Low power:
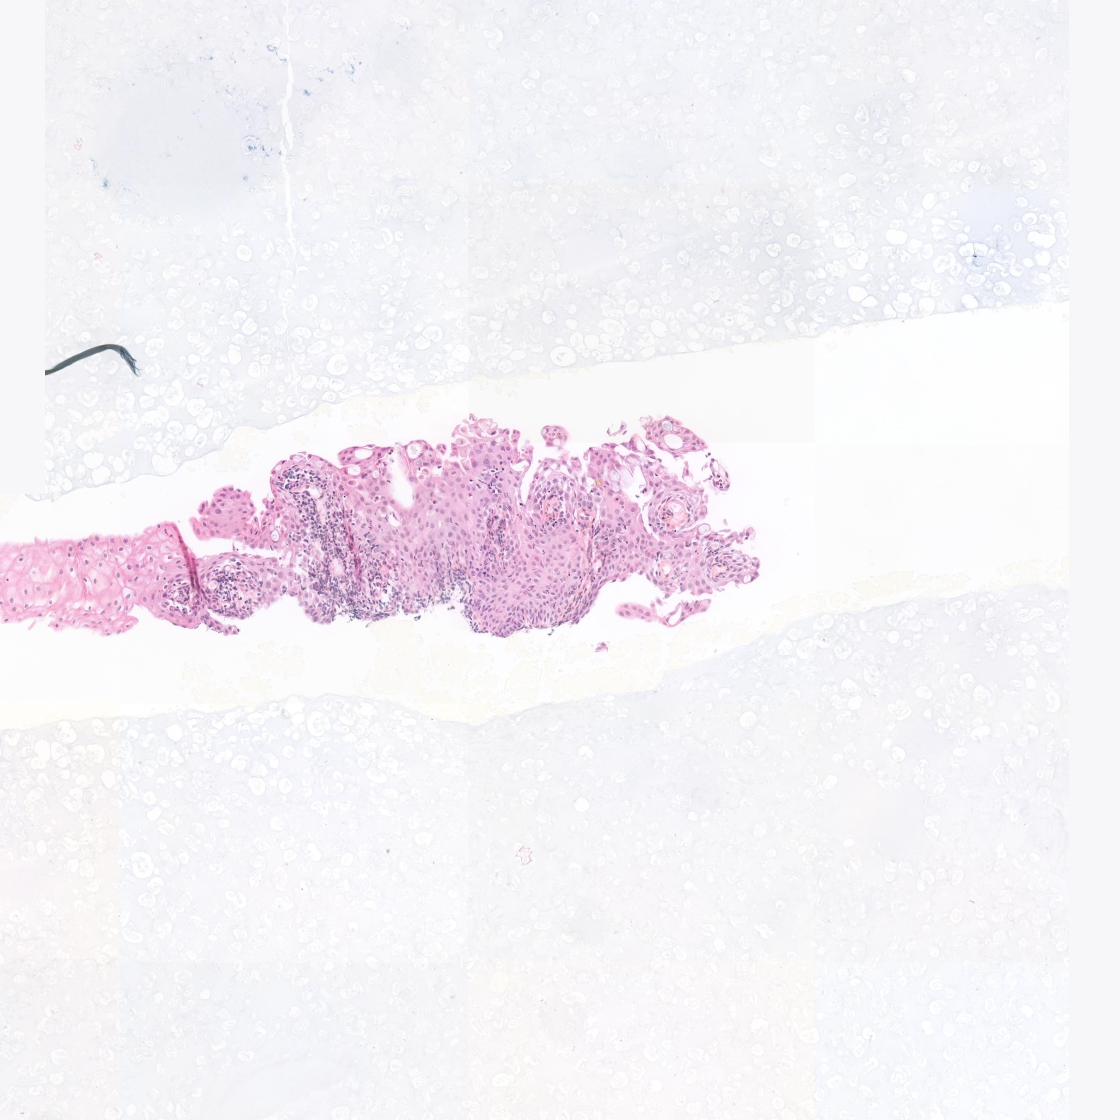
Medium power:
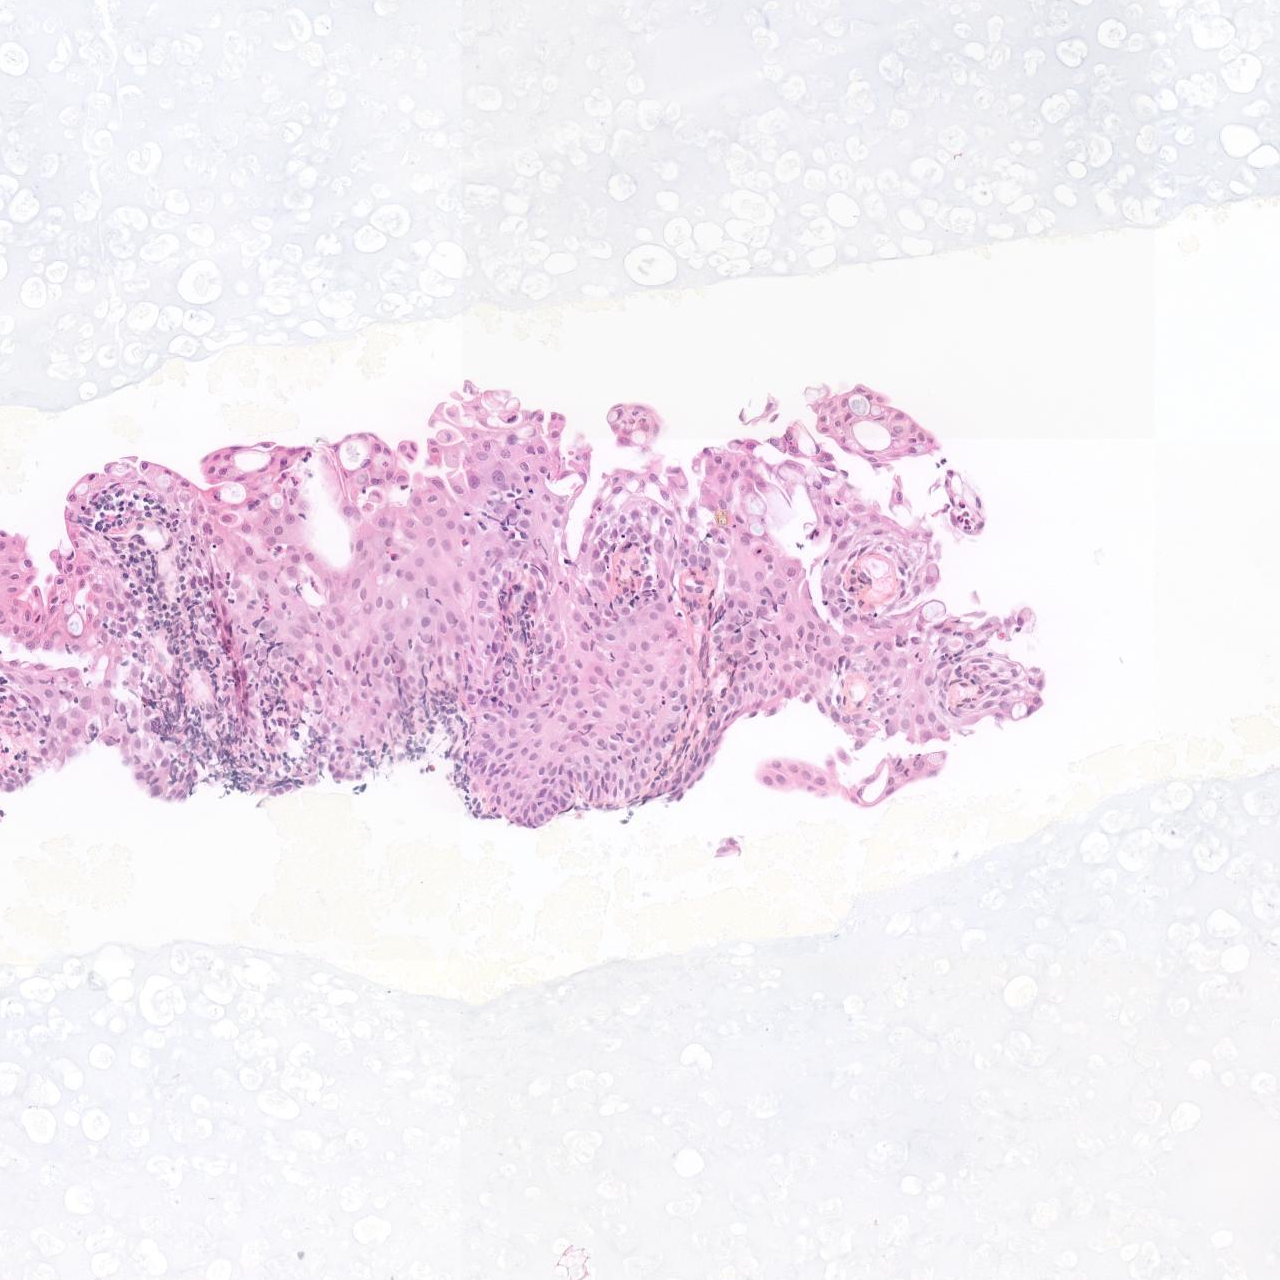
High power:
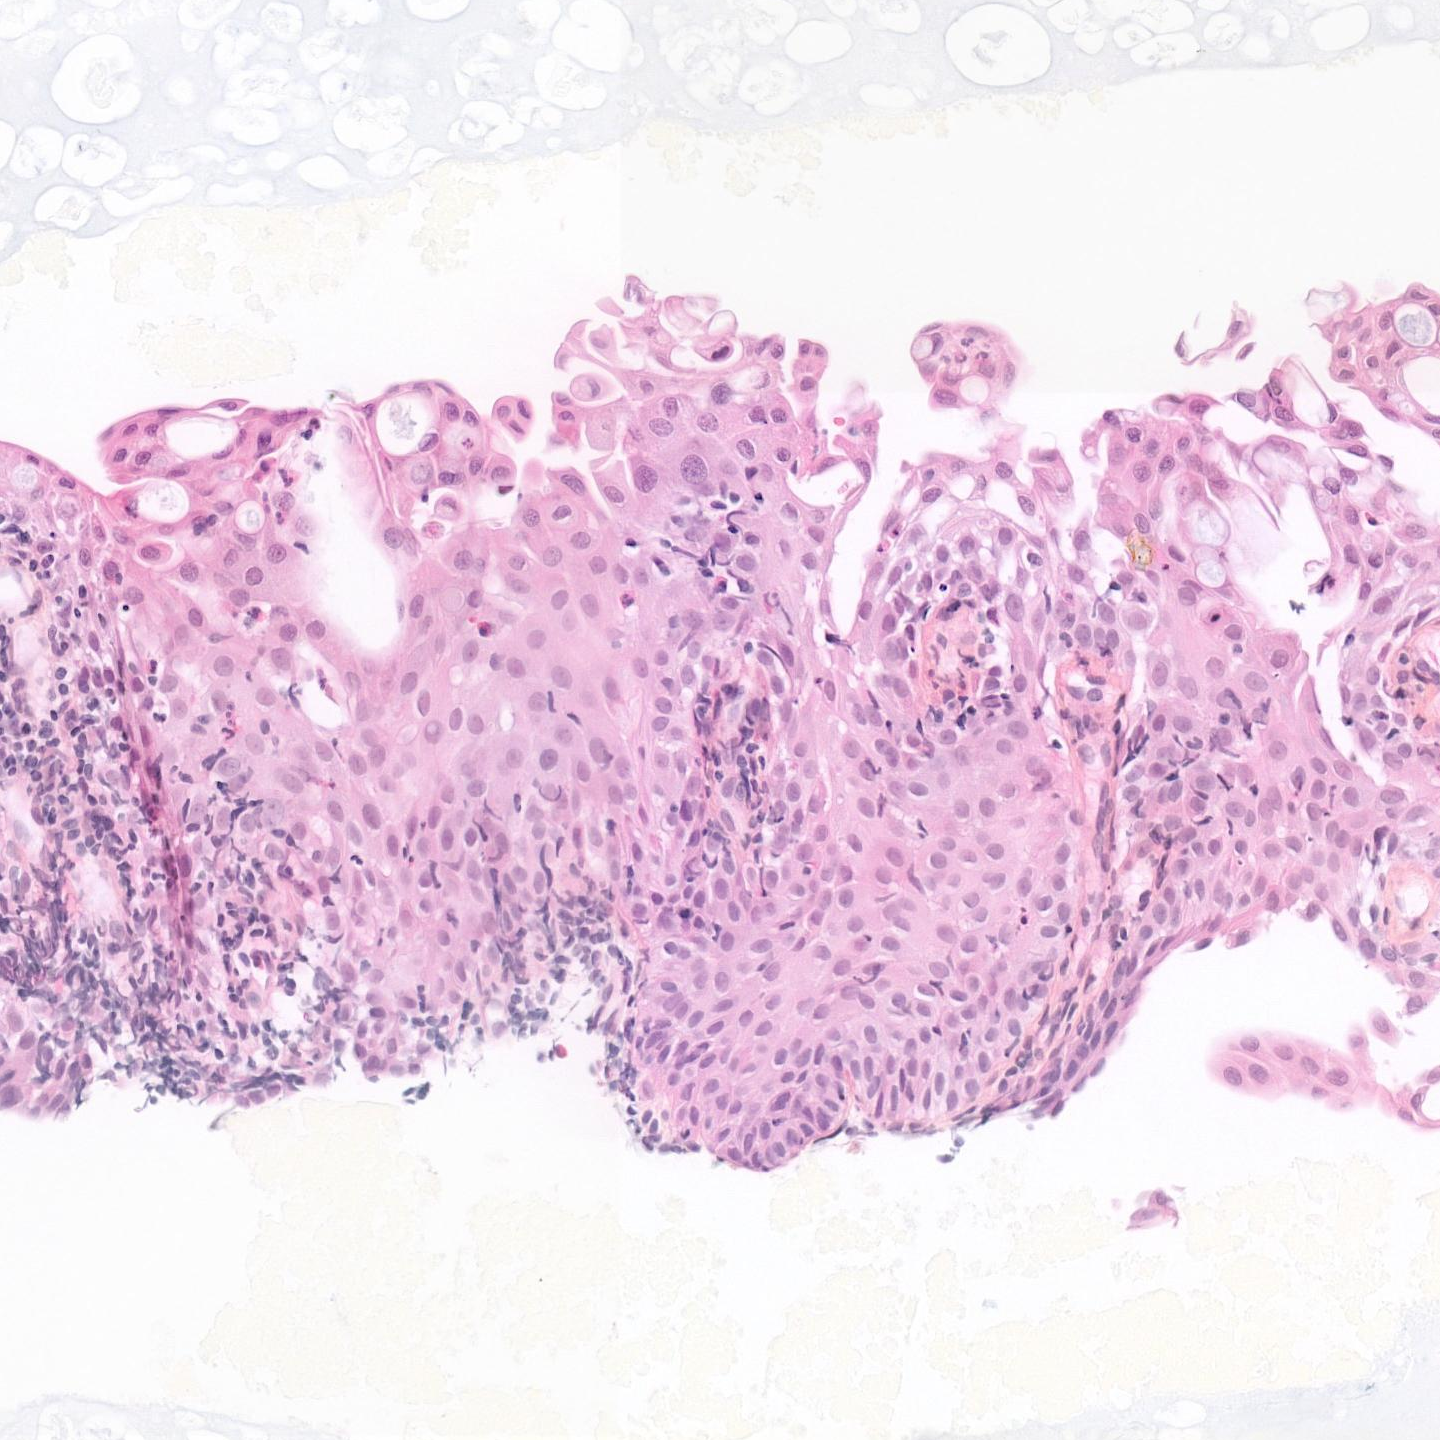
Biopsy of the uterine cervix.
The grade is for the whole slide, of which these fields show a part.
Most severe finding on the slide: benign (normal or subnormal).